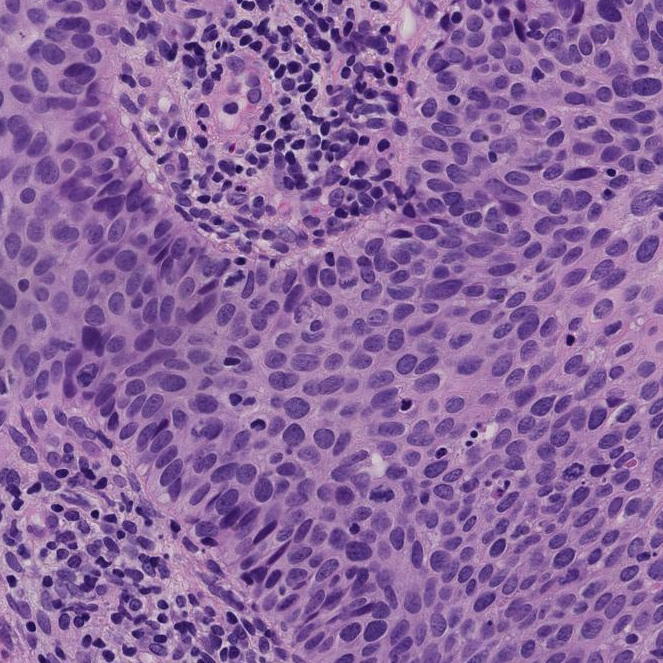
Biopsy of the uterine cervix.
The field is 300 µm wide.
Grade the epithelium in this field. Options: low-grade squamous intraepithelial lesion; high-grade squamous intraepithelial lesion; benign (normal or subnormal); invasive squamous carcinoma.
Invasive squamous carcinoma.